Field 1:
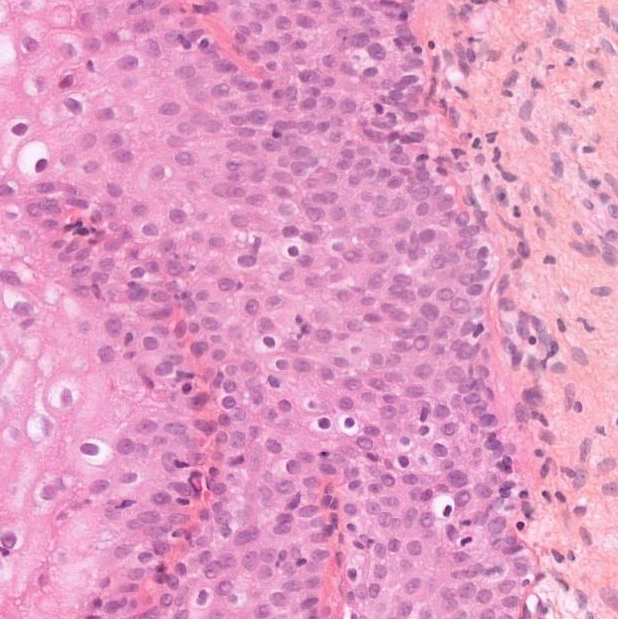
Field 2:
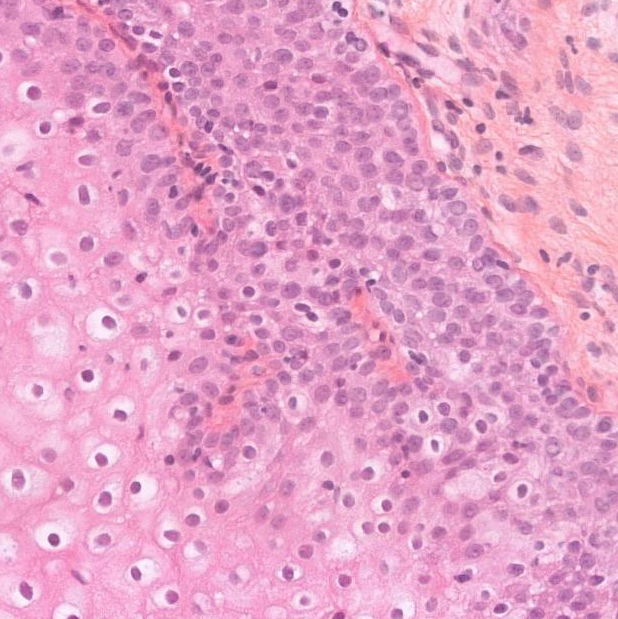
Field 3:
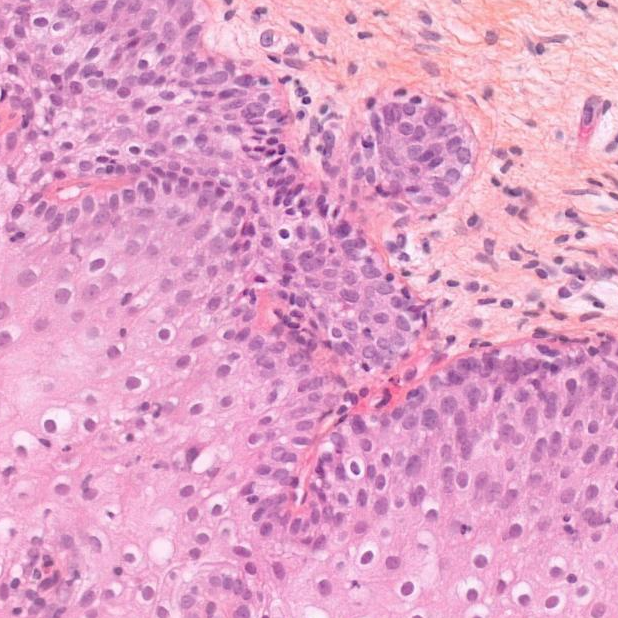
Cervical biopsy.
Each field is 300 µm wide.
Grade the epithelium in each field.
Field 1: benign.
Field 2: benign.
Field 3: benign.